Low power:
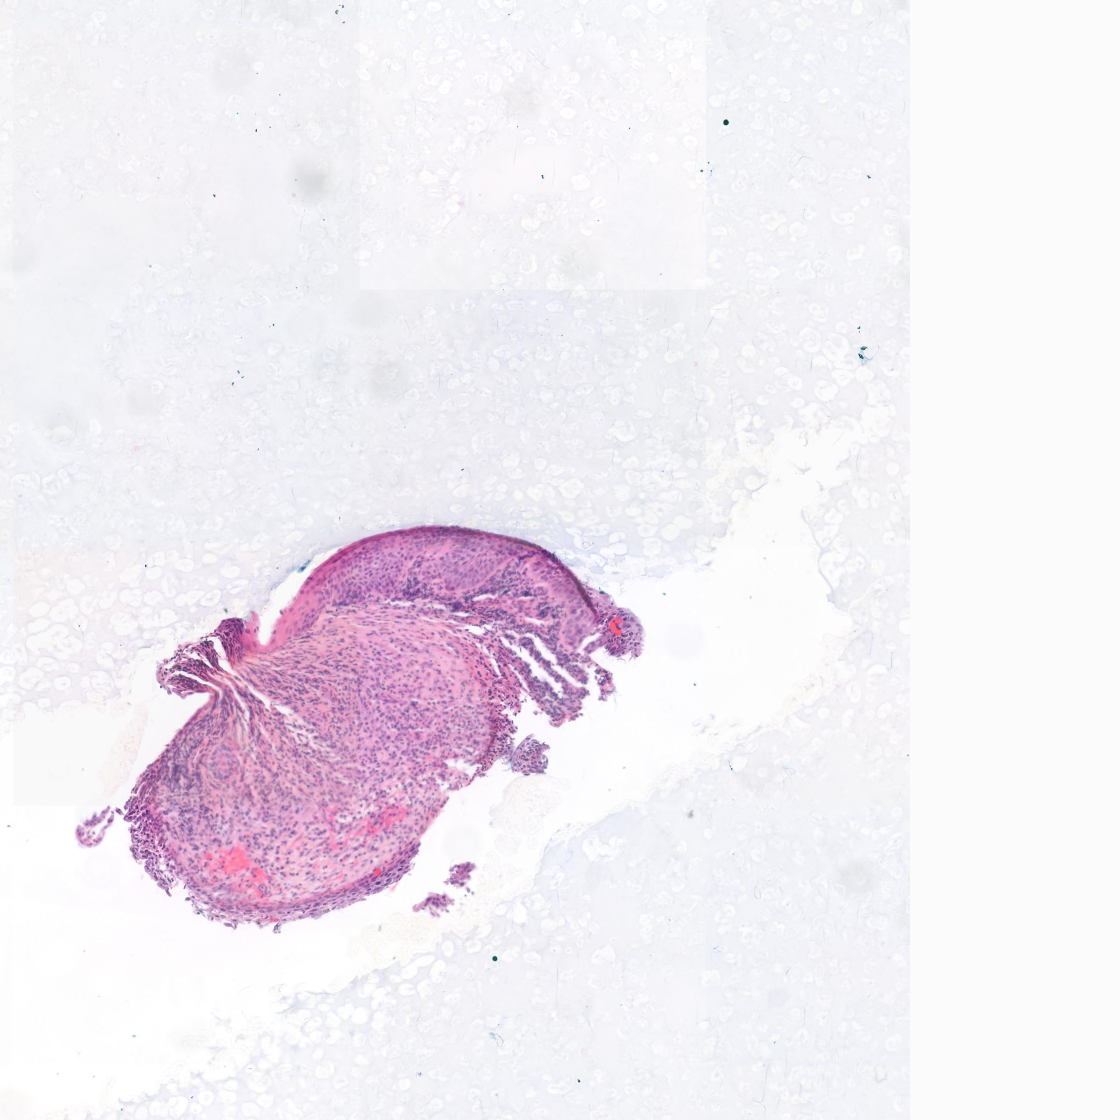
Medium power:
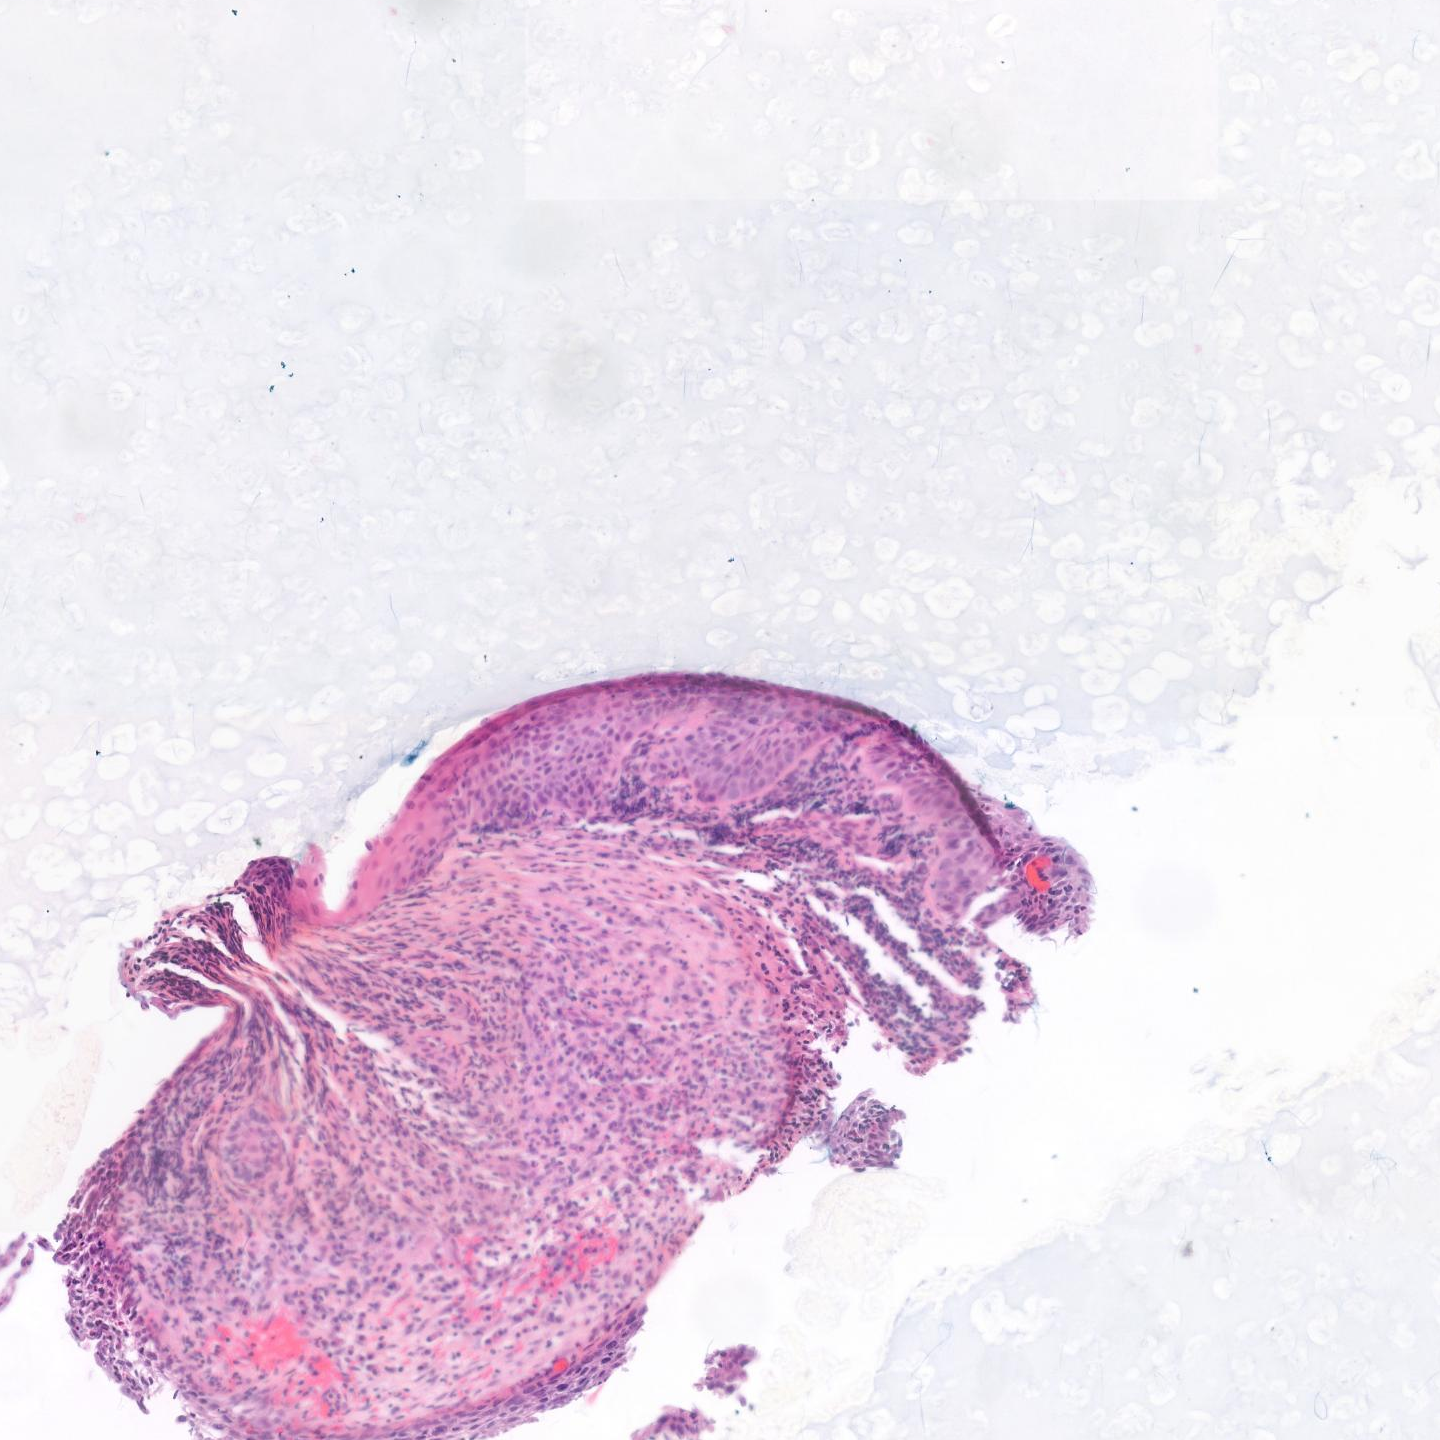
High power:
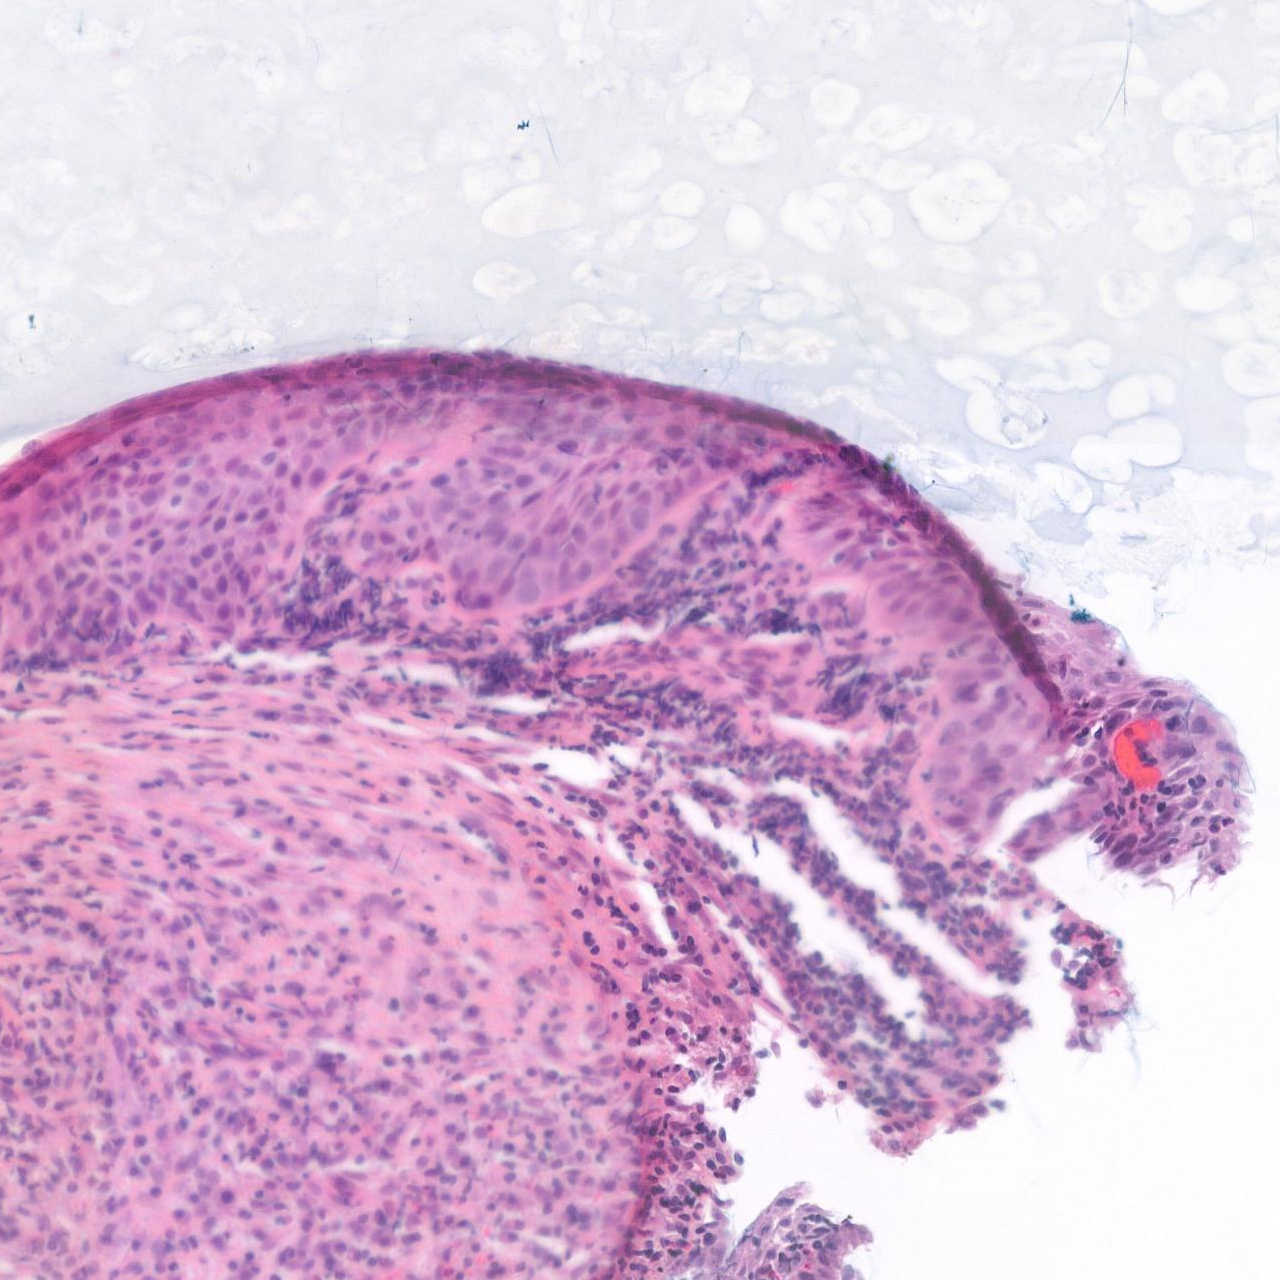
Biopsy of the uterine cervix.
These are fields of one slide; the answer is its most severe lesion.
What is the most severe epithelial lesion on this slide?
HSIL (high-grade squamous intraepithelial lesion).